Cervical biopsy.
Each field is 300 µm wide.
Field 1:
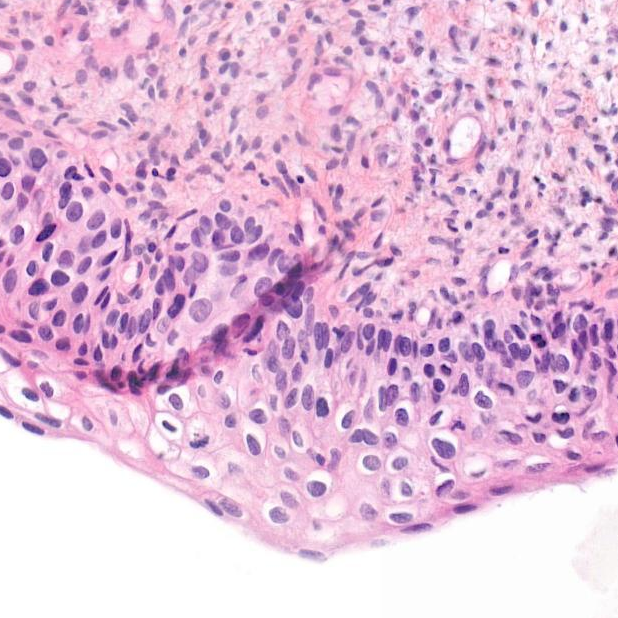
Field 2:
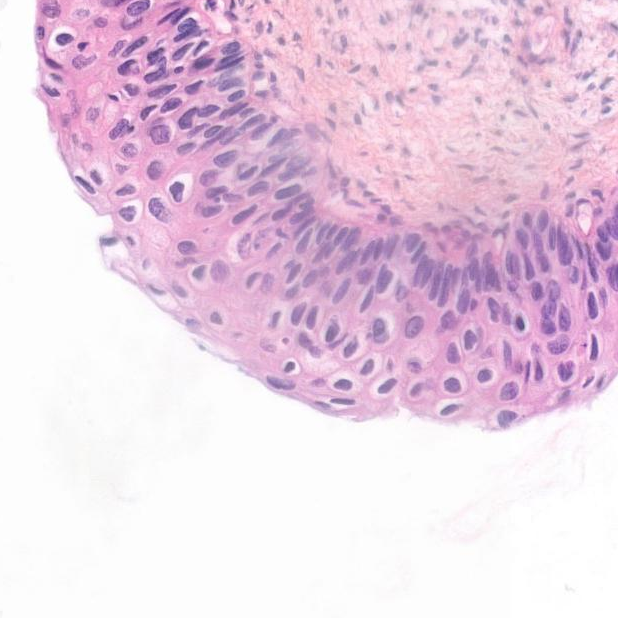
Field 1: LSIL (low-grade squamous intraepithelial lesion).
Field 2: LSIL (low-grade squamous intraepithelial lesion).